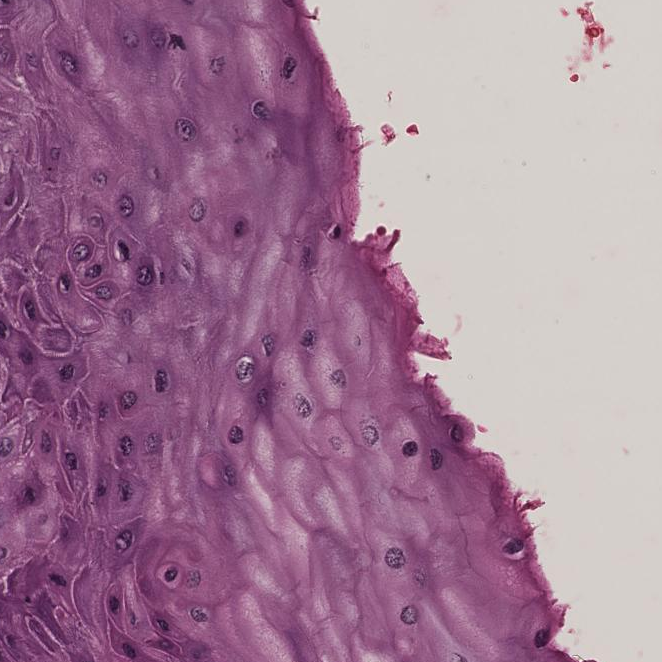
Cervical biopsy.
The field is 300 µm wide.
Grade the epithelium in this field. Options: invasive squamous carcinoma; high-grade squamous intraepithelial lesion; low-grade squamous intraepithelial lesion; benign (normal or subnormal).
Benign (normal or subnormal).